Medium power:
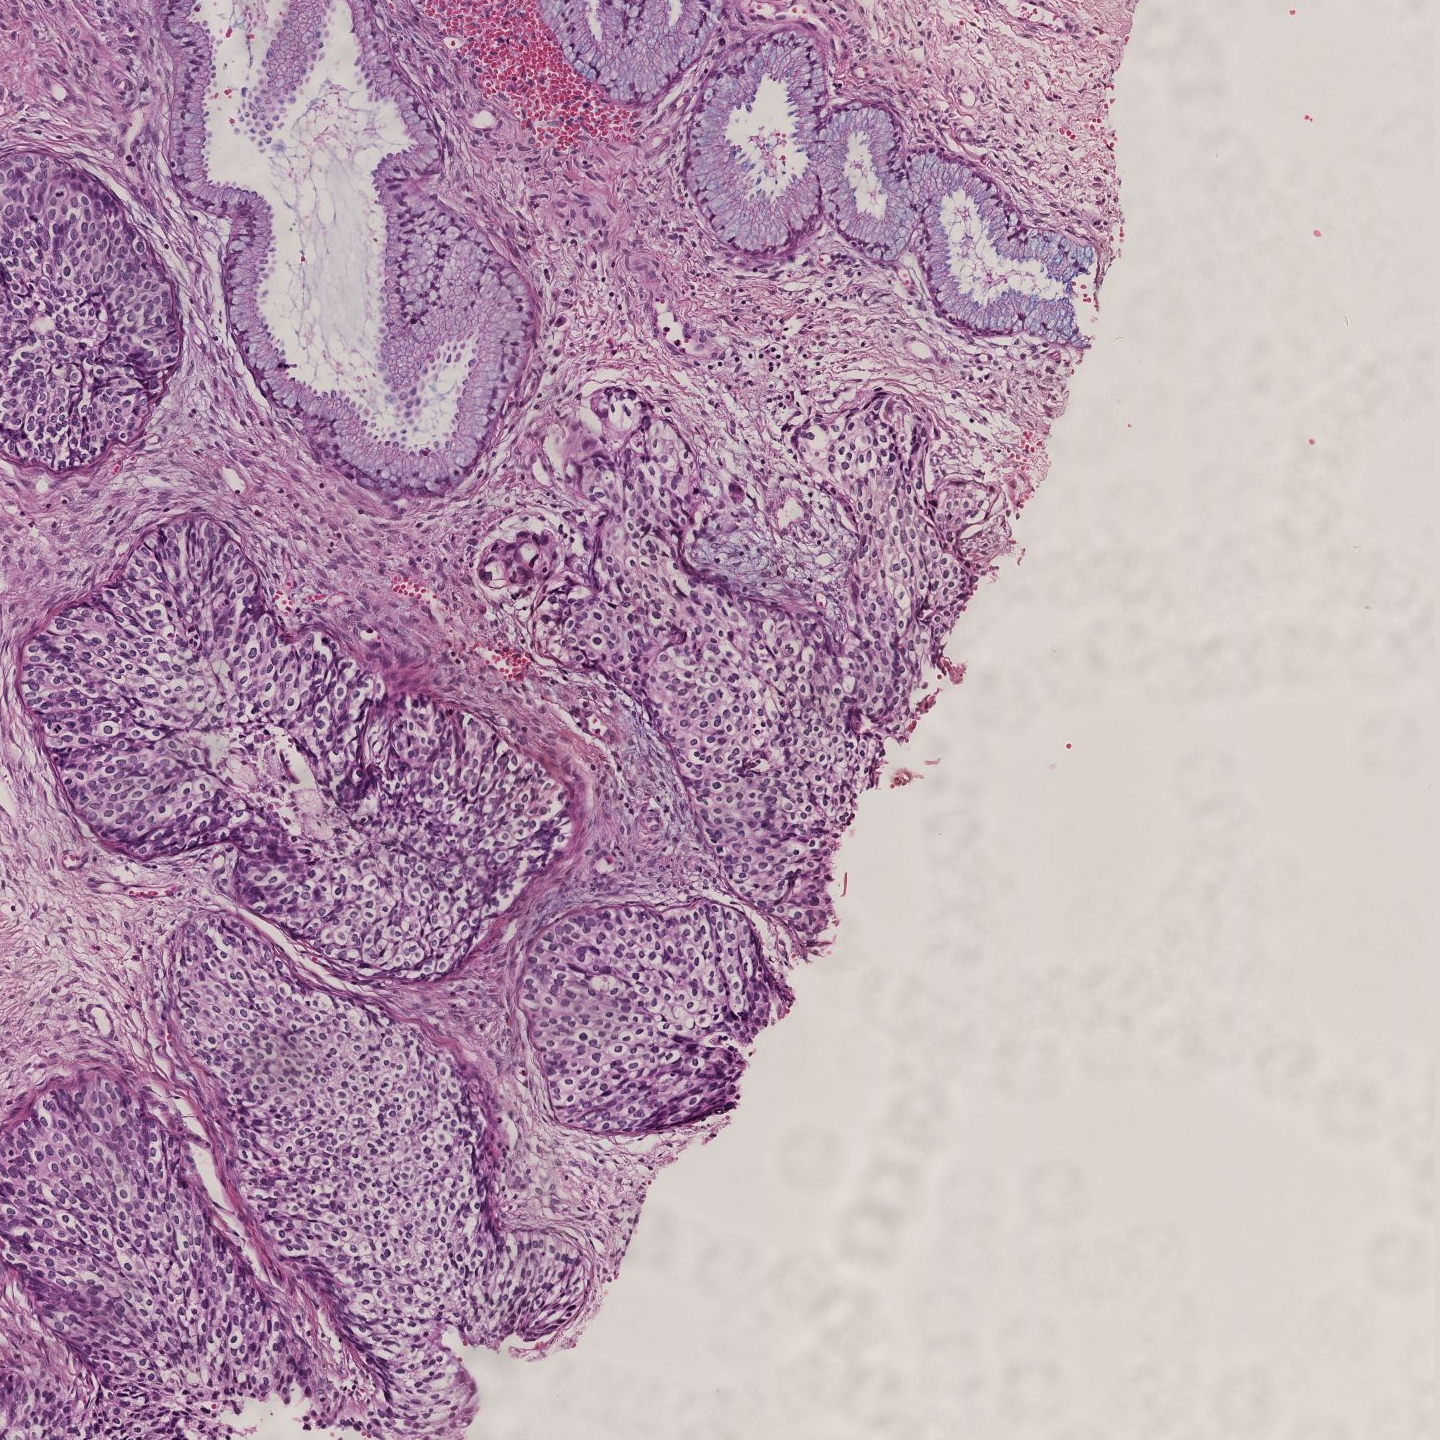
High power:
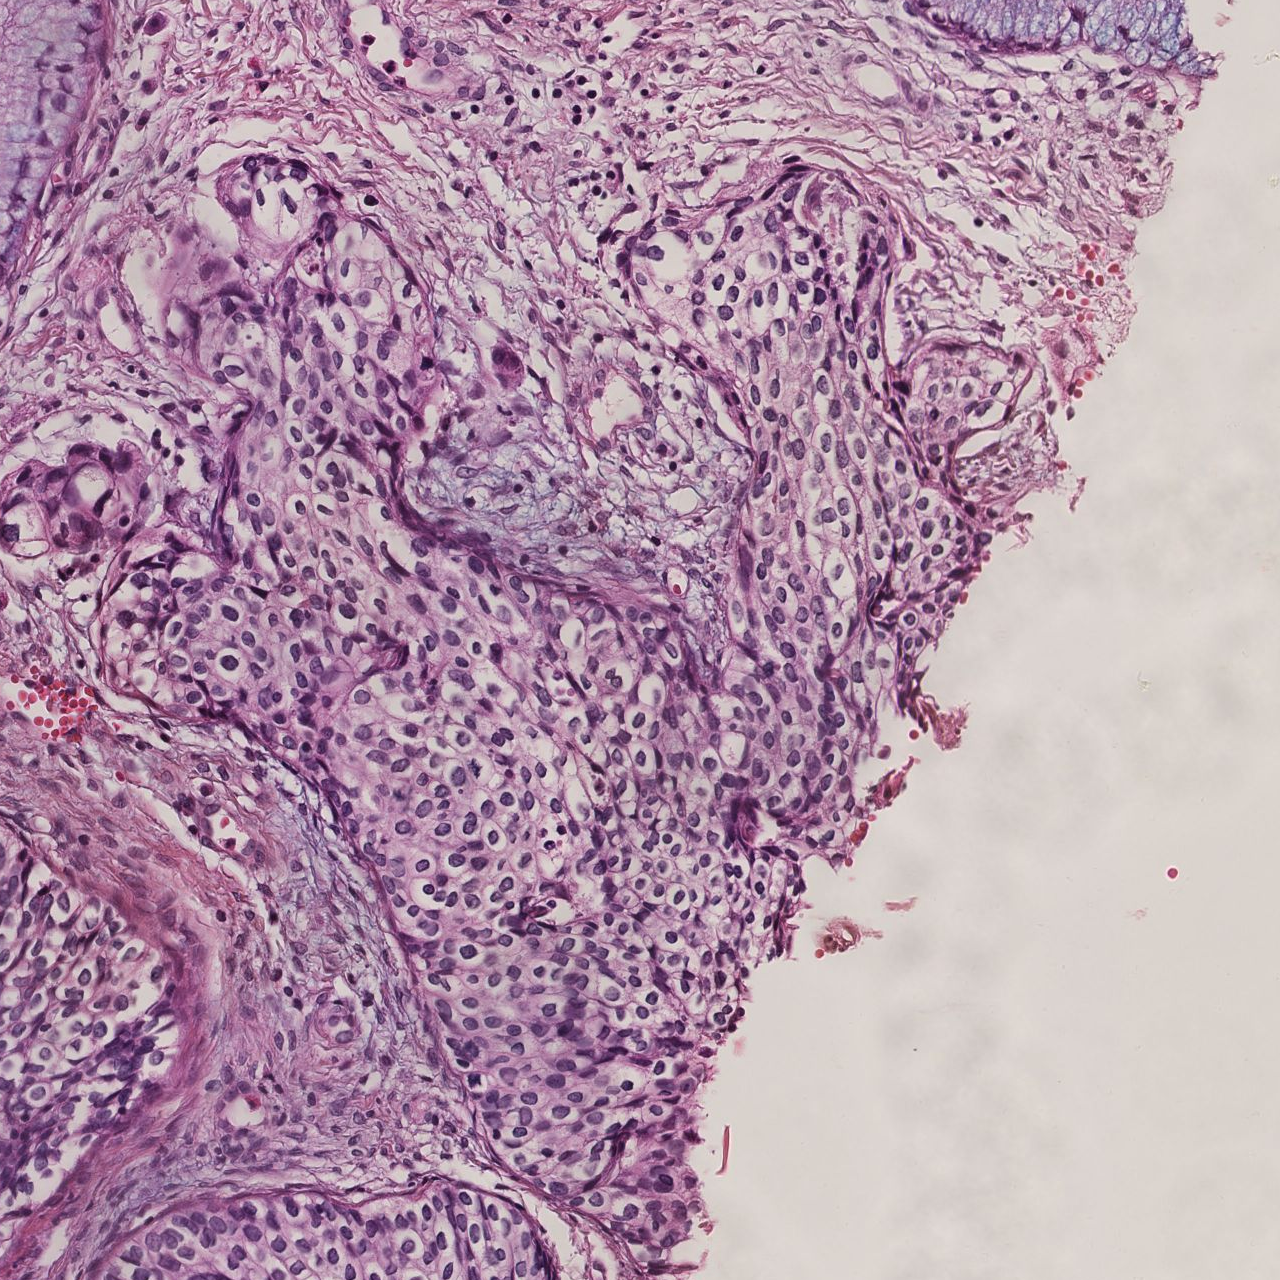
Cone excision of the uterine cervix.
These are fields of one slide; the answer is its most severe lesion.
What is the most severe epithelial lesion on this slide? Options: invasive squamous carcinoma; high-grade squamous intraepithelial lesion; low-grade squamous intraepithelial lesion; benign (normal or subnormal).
Invasive squamous carcinoma.